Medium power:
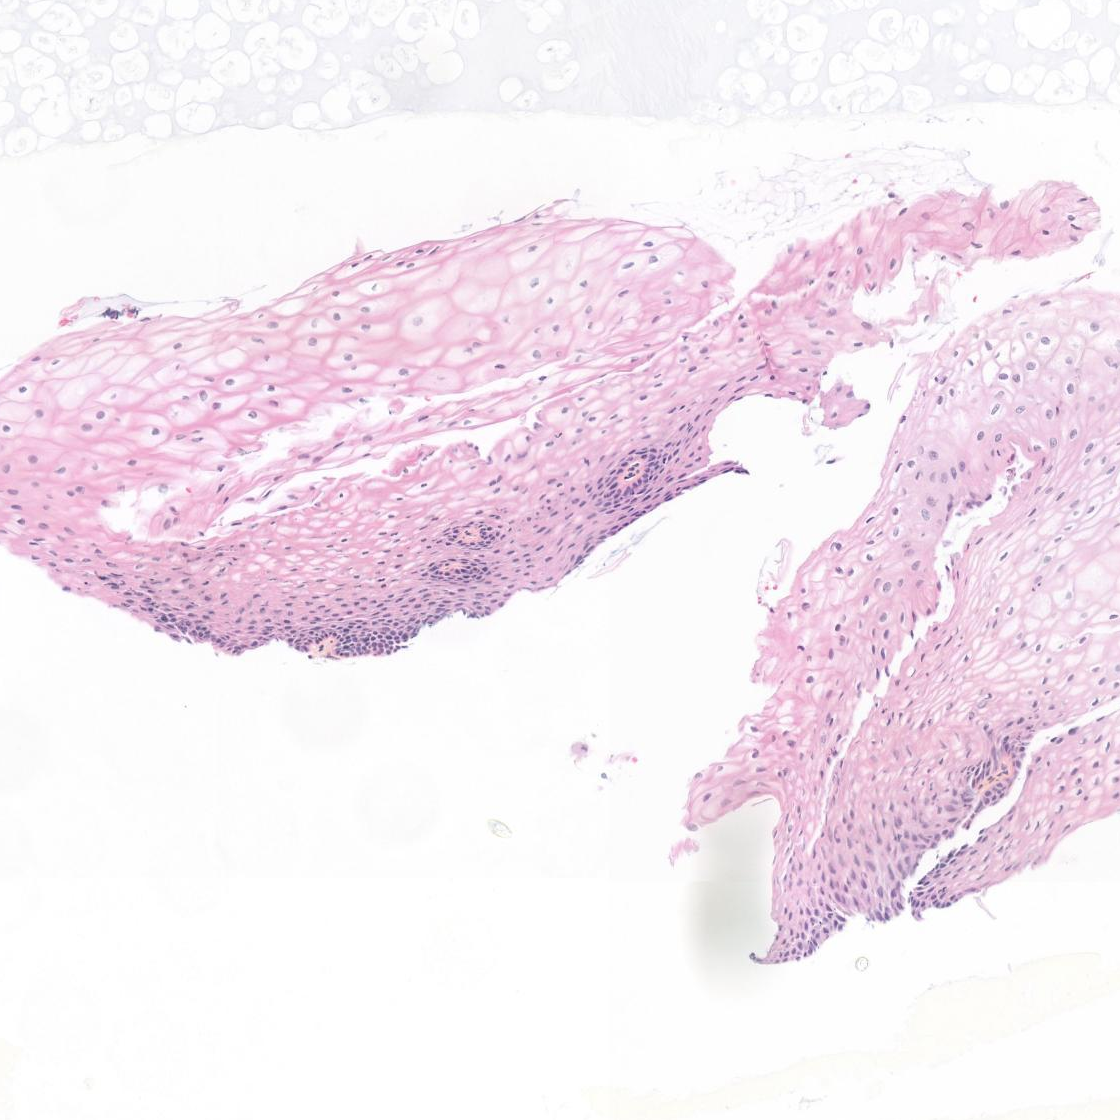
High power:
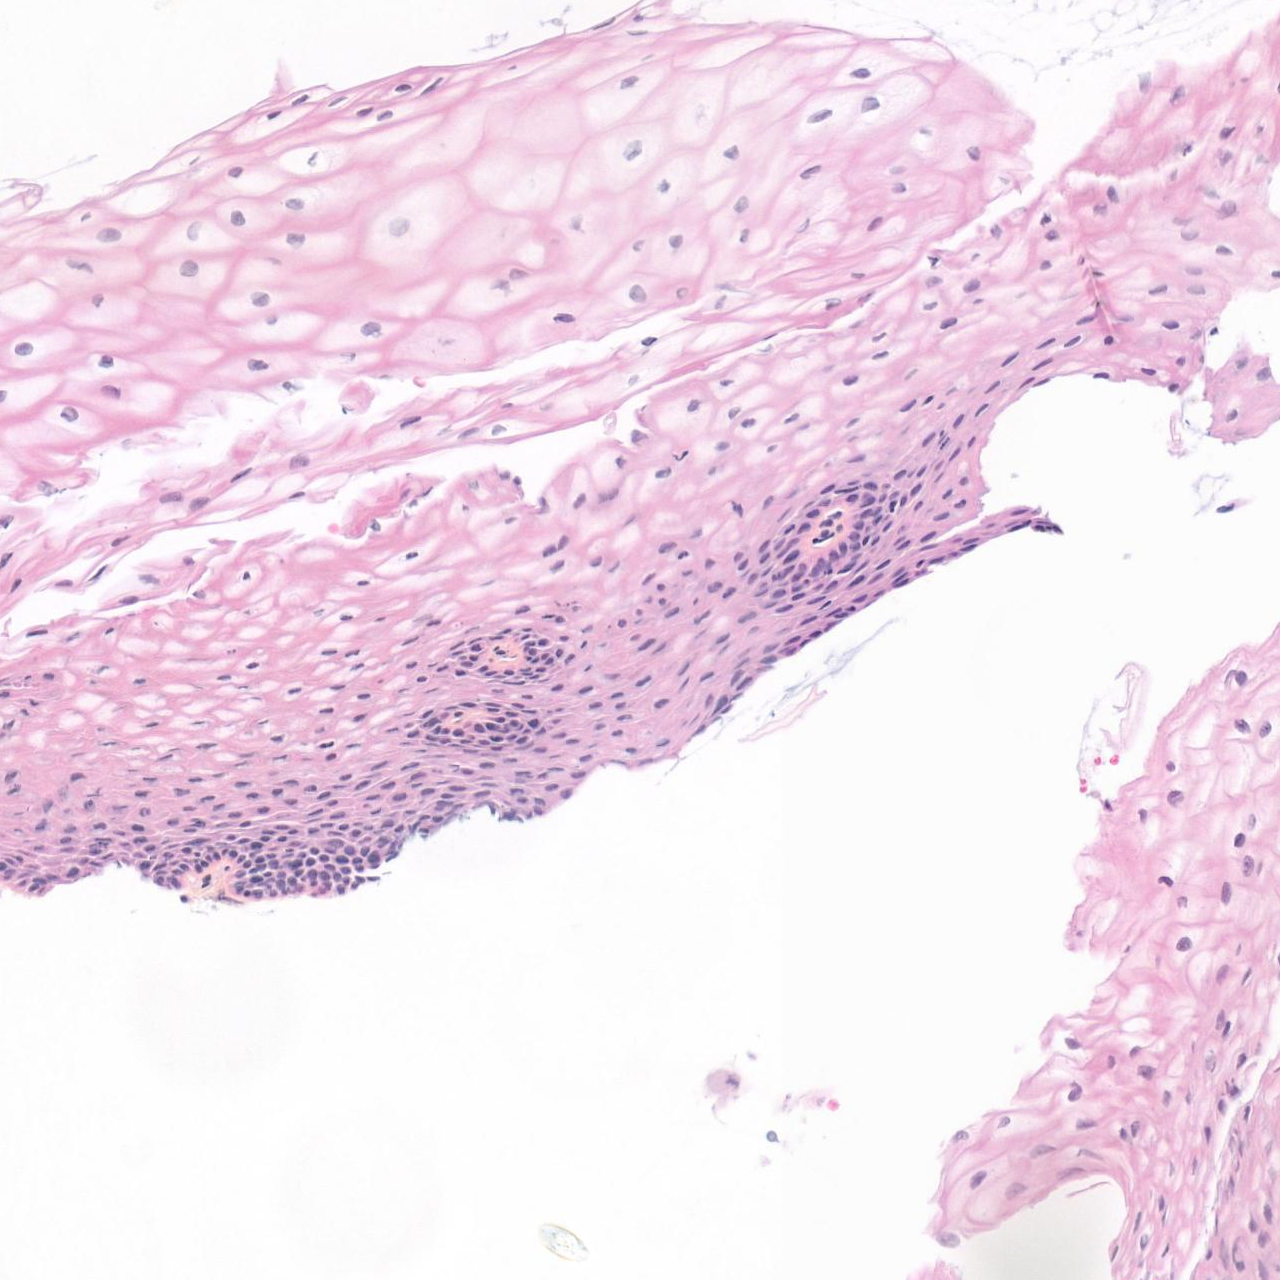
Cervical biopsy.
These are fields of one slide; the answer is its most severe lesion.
Benign.